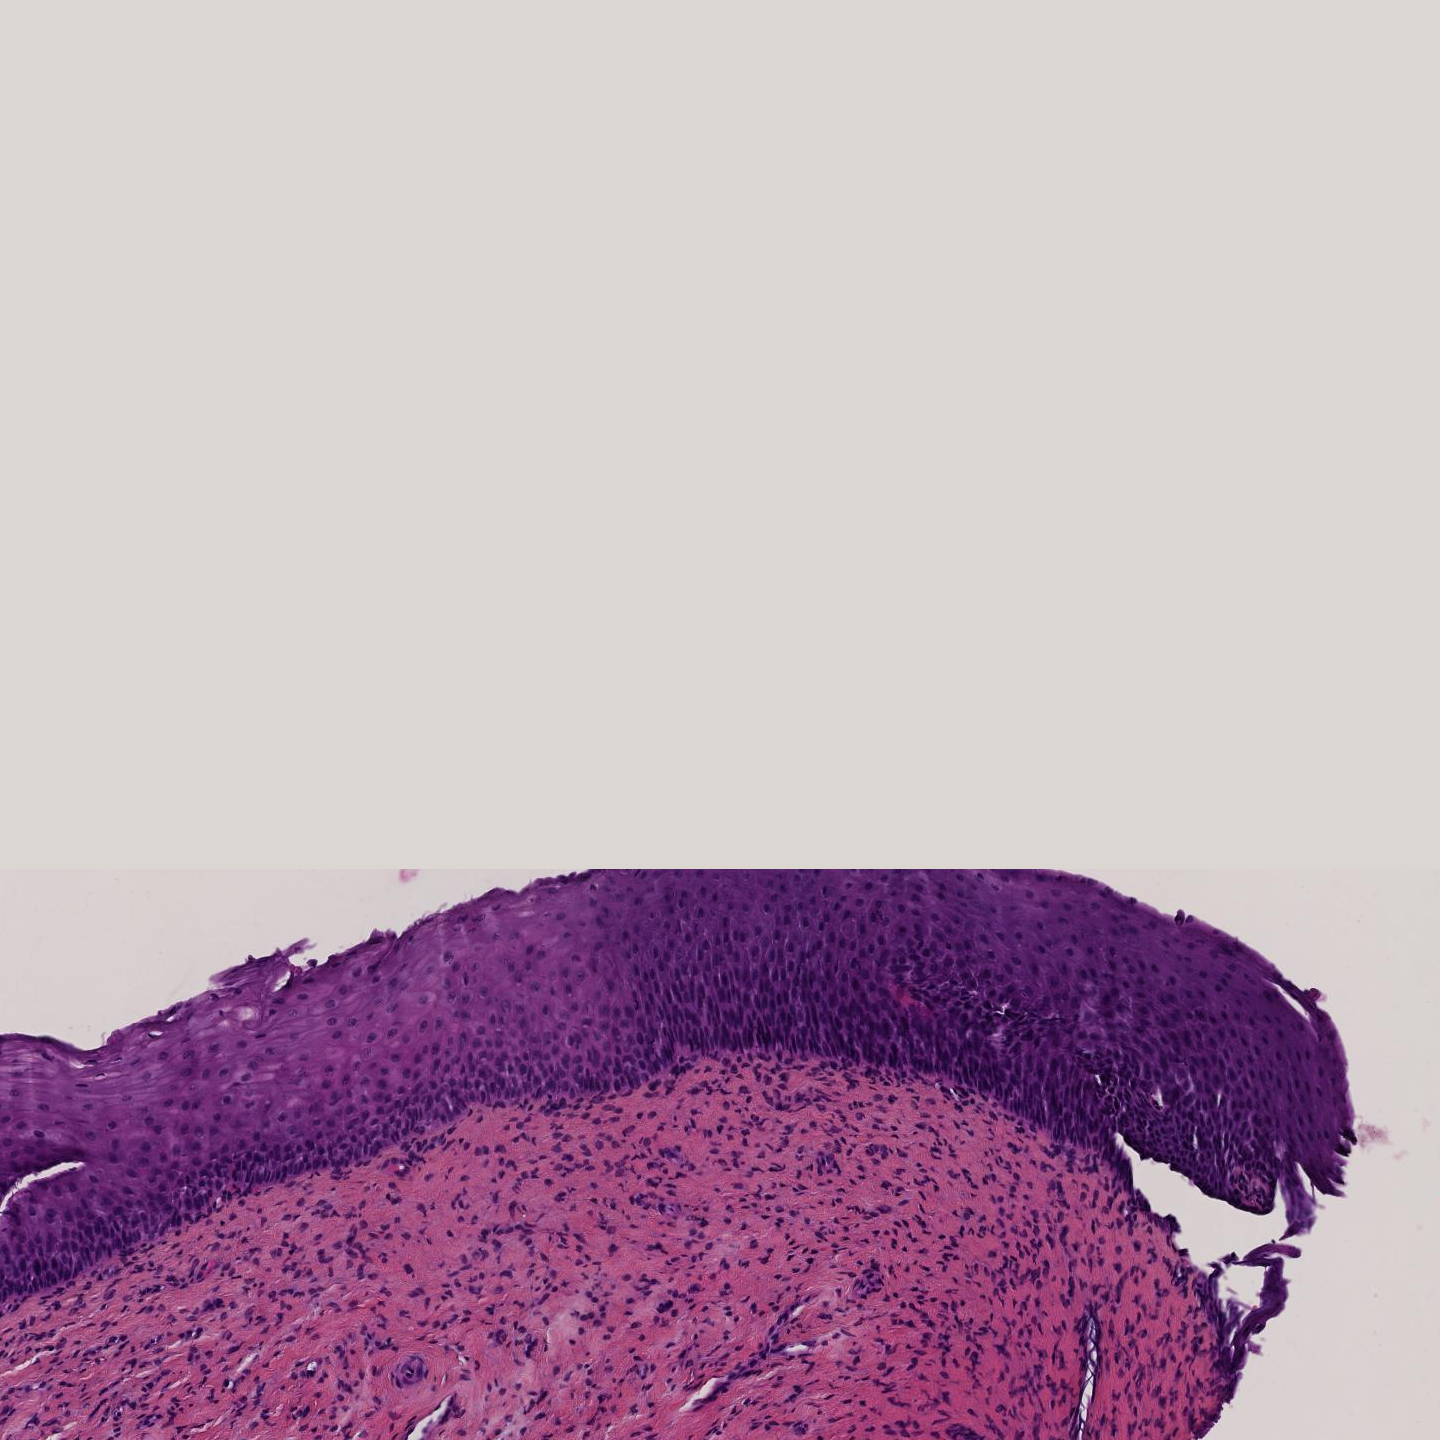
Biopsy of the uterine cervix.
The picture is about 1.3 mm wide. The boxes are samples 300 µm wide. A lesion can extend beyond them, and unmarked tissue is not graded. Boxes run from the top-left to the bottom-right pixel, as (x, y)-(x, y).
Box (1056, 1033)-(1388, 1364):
Benign.
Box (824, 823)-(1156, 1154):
Benign.
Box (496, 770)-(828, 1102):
Benign.
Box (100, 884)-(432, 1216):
Benign.